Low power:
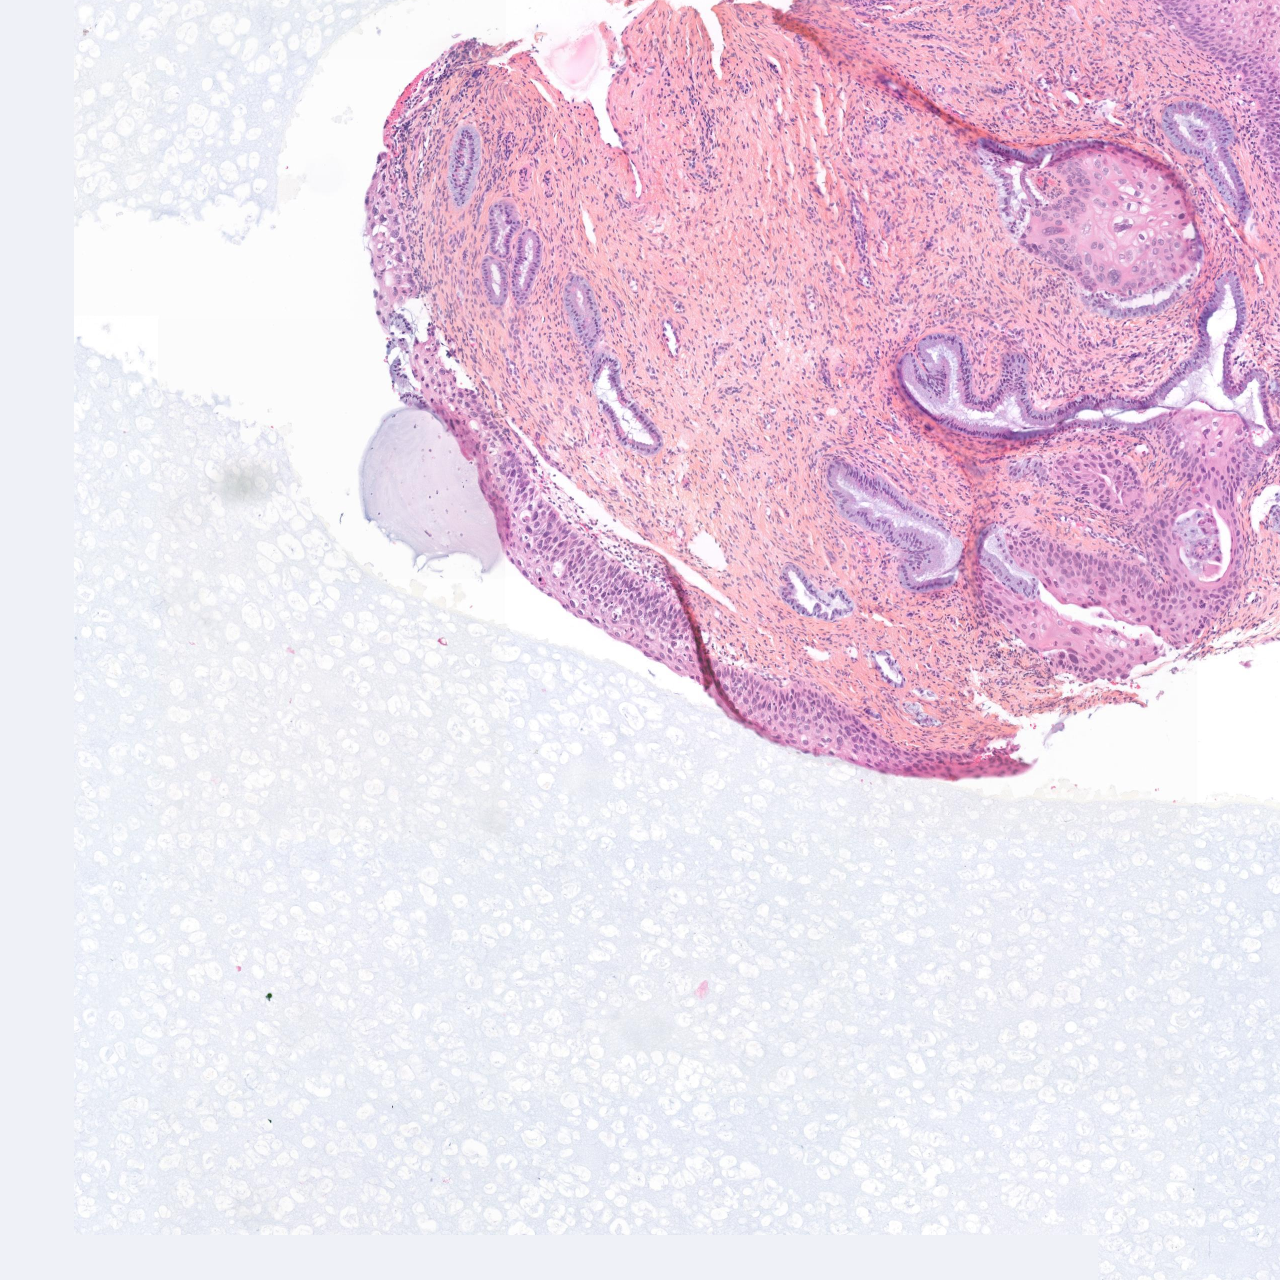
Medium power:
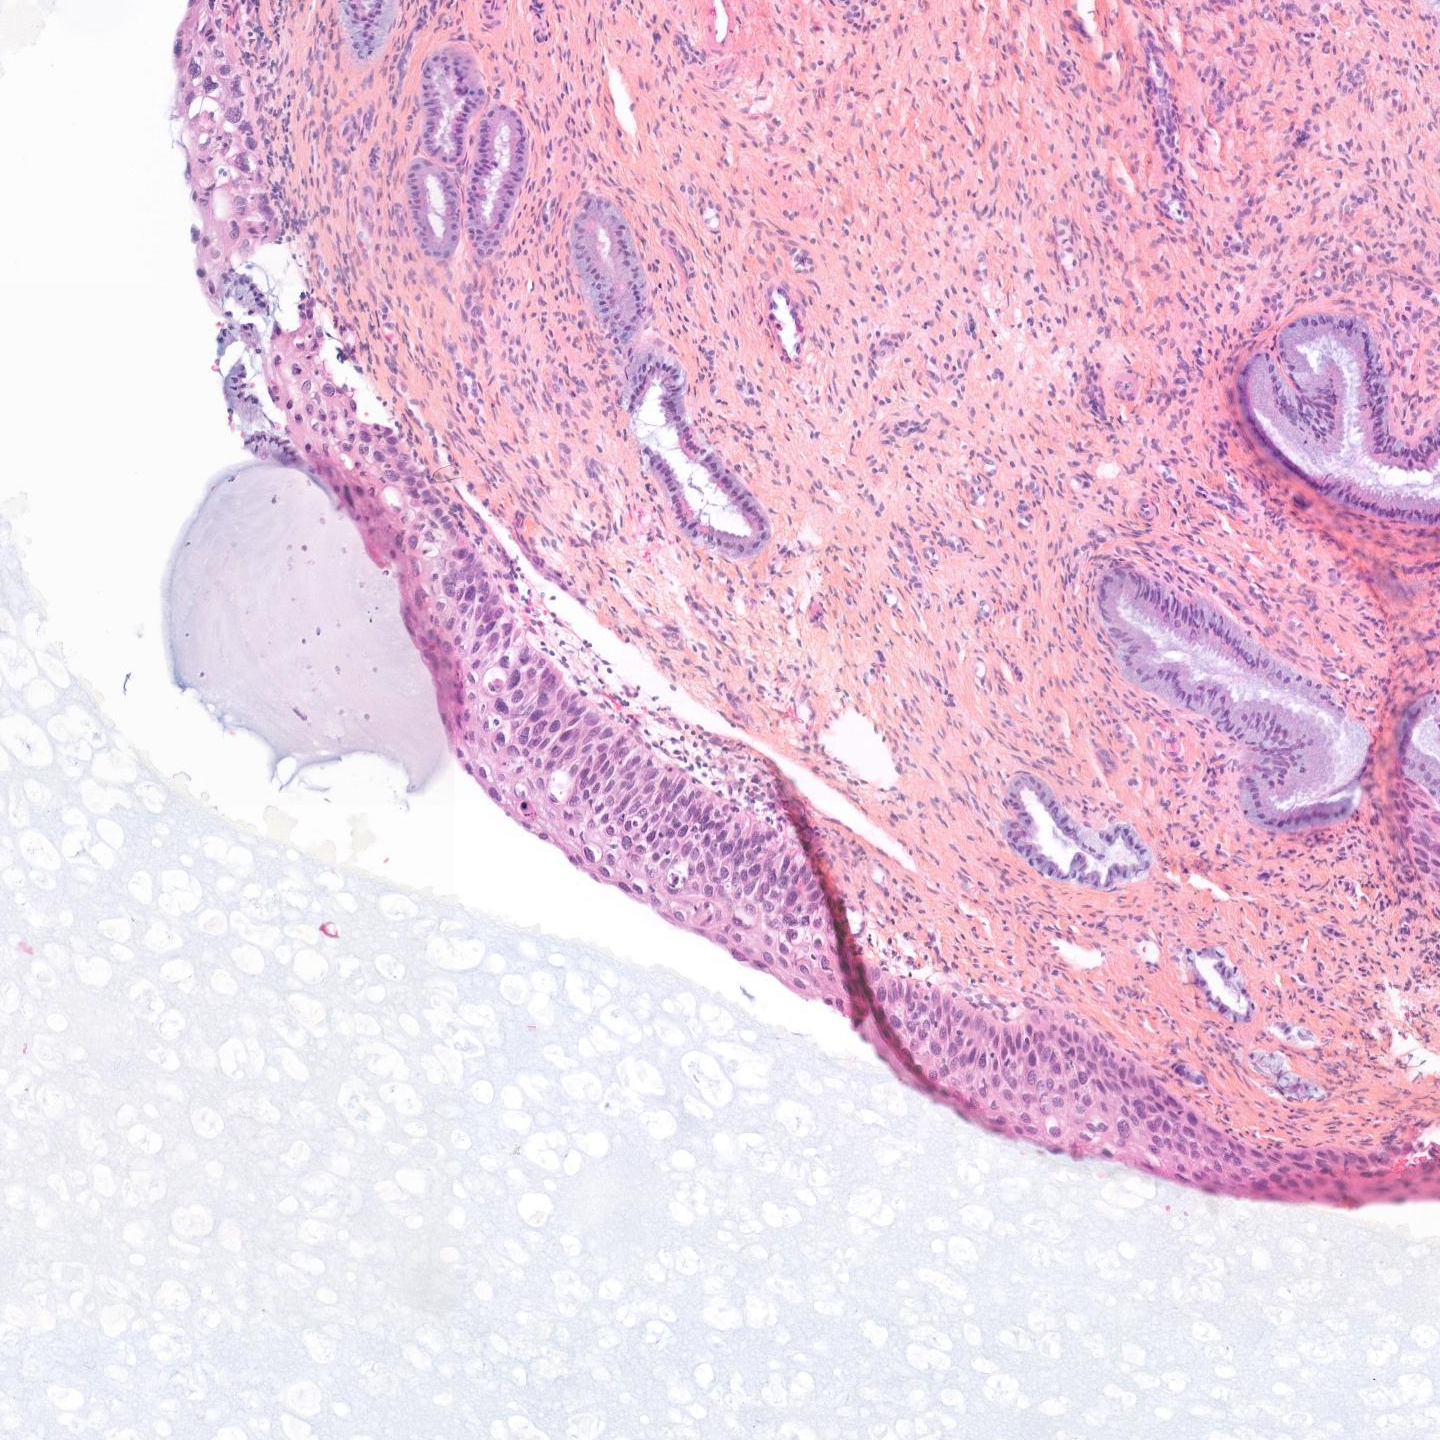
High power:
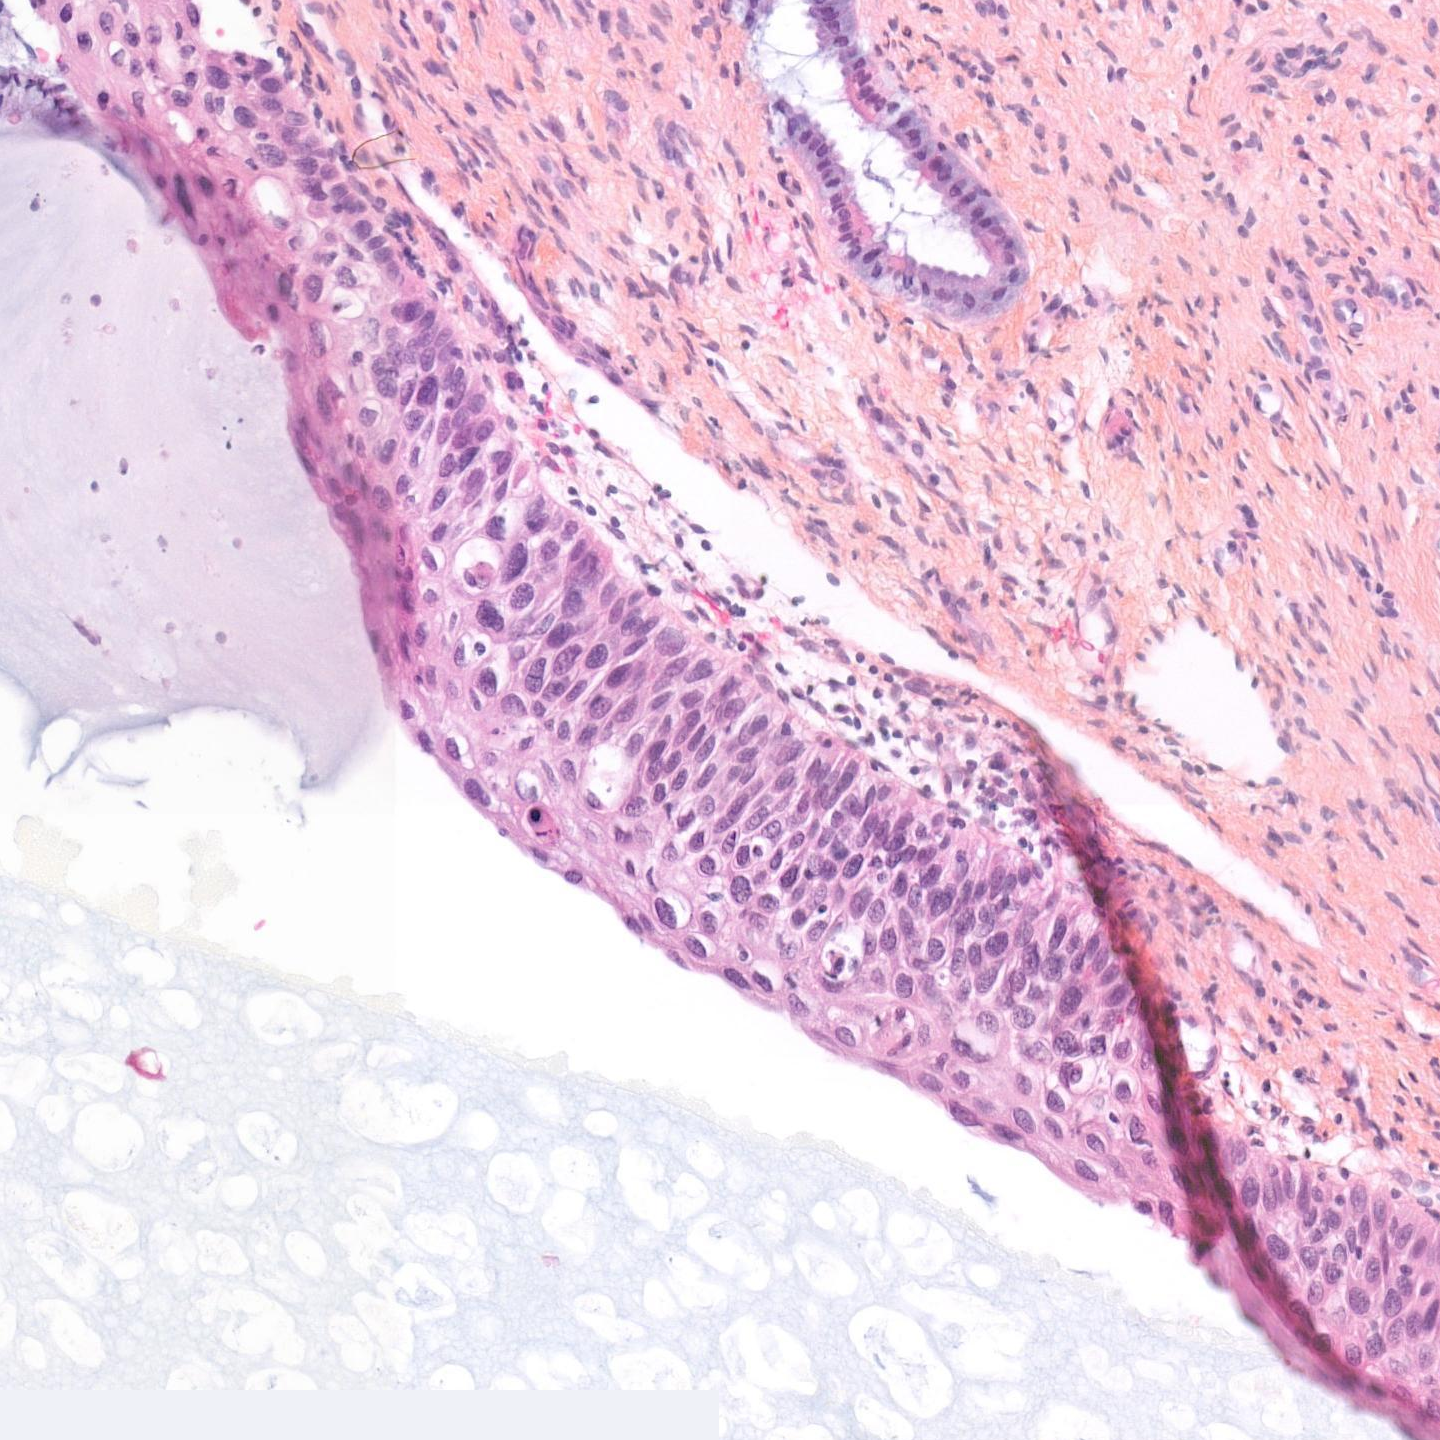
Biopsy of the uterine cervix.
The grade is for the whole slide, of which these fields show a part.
Most severe finding on the slide: low-grade squamous intraepithelial lesion.